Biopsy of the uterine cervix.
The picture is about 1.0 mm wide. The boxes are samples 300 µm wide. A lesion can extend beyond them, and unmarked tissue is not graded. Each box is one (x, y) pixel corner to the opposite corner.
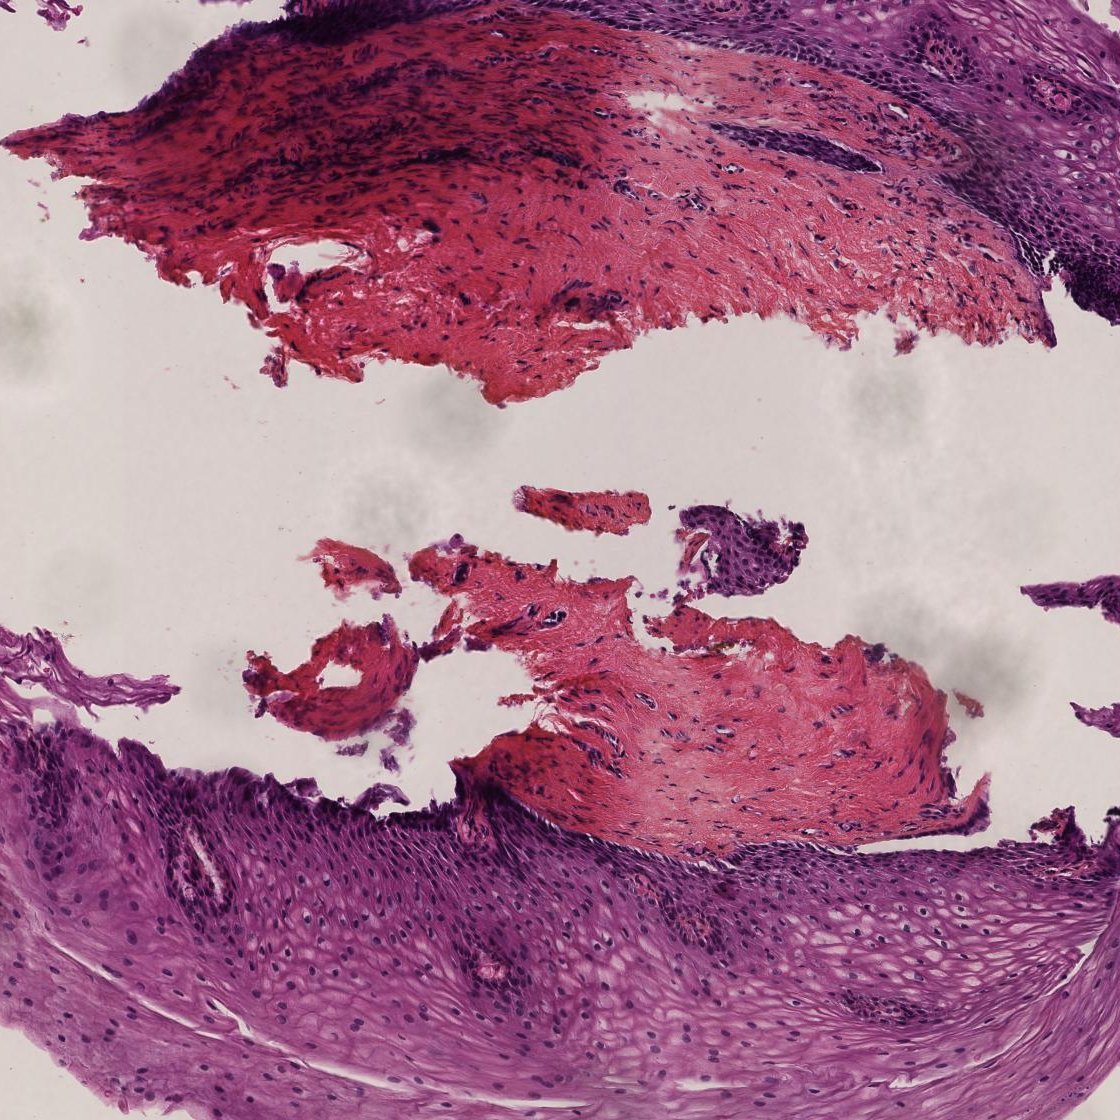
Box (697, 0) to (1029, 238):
Benign (normal or subnormal).
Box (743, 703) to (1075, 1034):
Benign (normal or subnormal).
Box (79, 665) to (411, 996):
Benign (normal or subnormal).